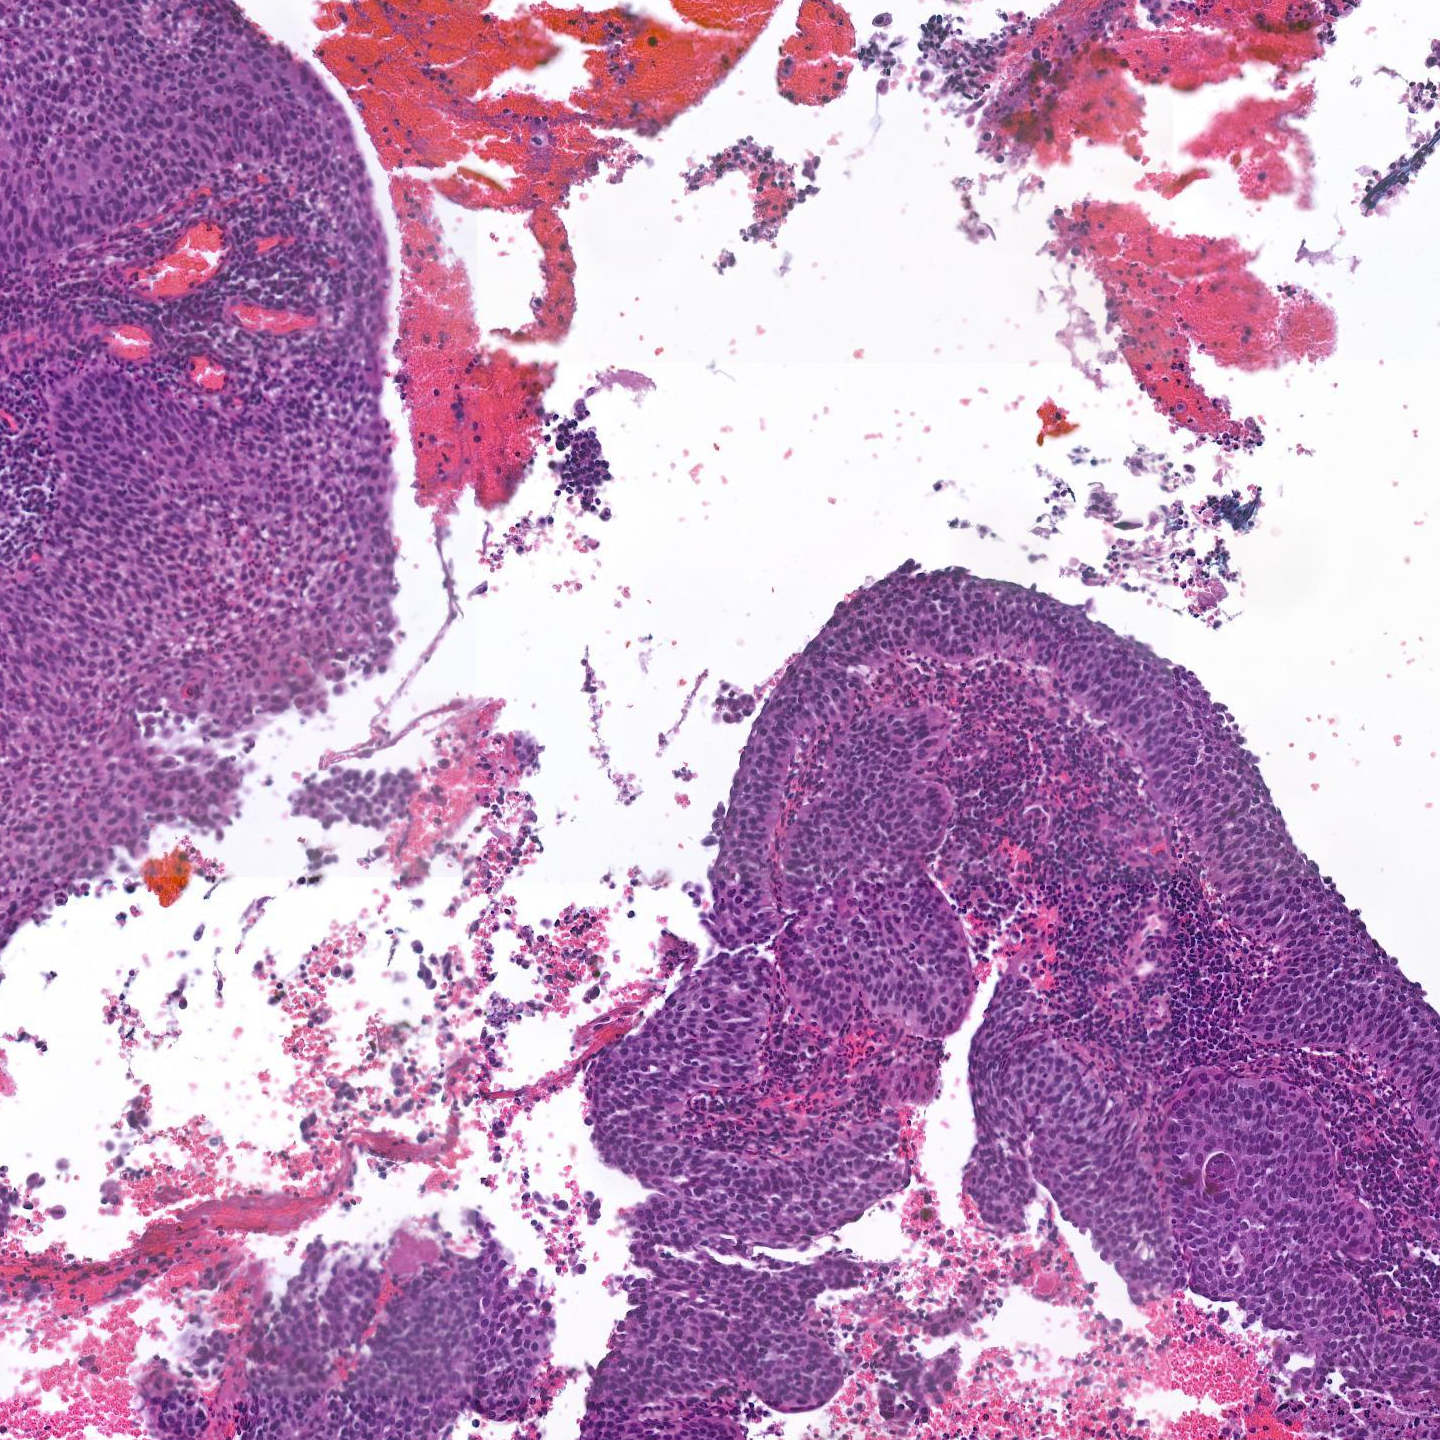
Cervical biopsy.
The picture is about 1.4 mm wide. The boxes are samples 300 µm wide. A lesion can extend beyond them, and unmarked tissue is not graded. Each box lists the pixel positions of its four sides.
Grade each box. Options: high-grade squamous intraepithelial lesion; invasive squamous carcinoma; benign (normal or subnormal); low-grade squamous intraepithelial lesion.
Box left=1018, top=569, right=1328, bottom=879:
High-grade squamous intraepithelial lesion.